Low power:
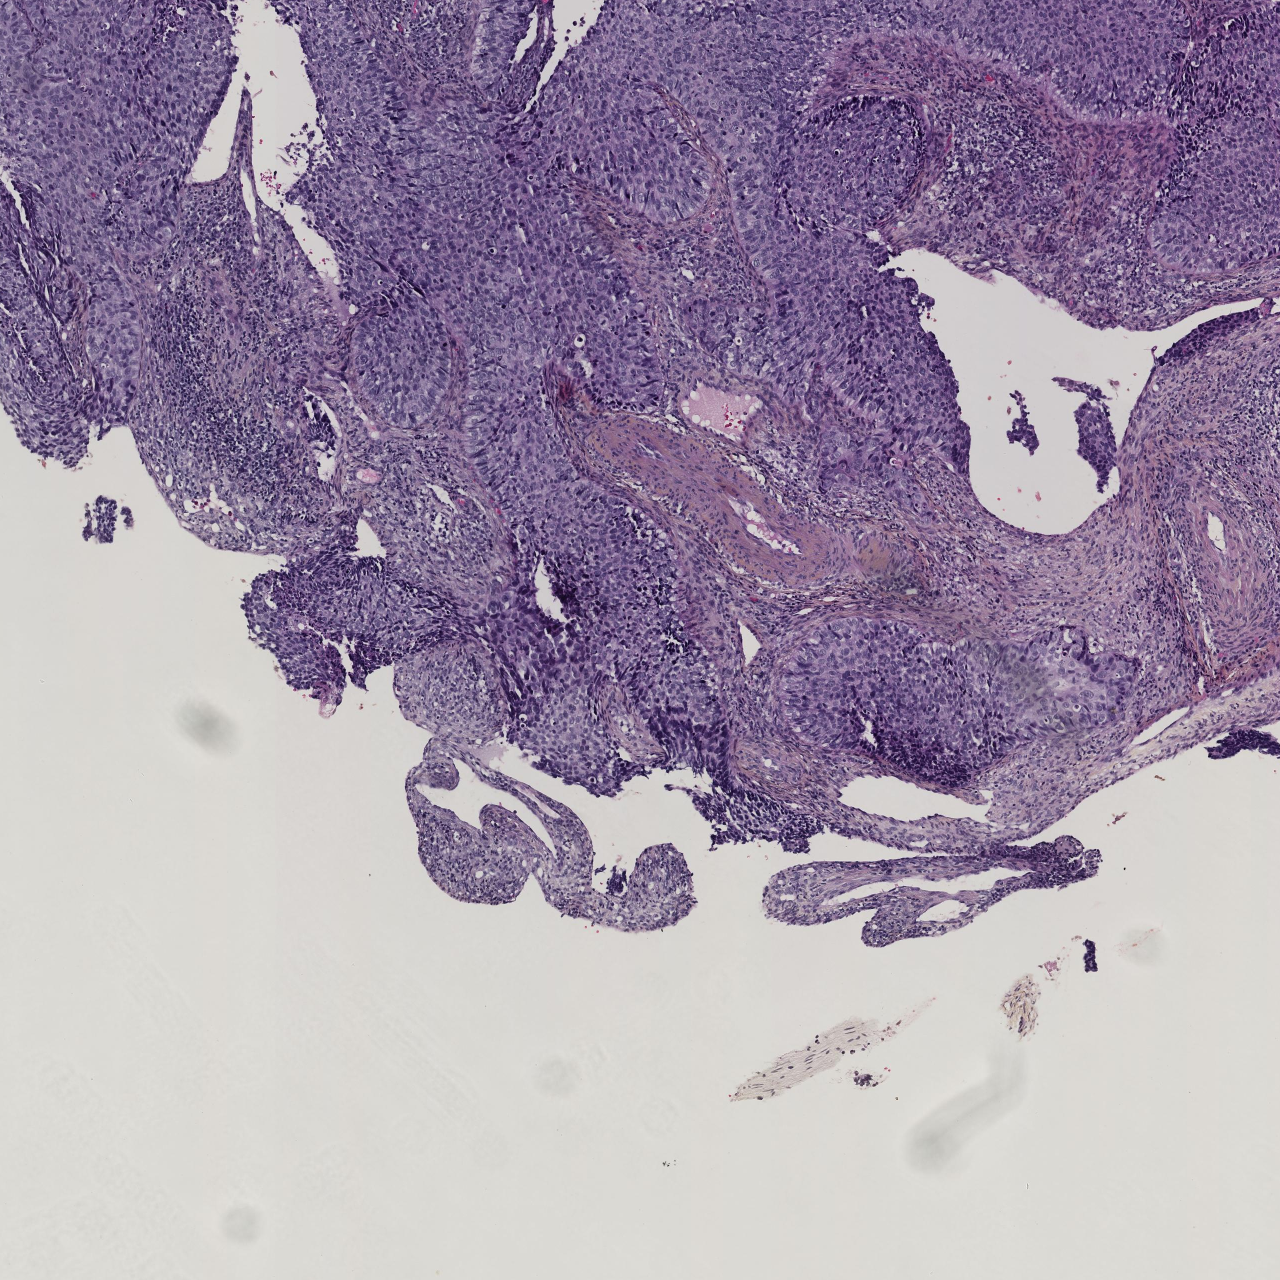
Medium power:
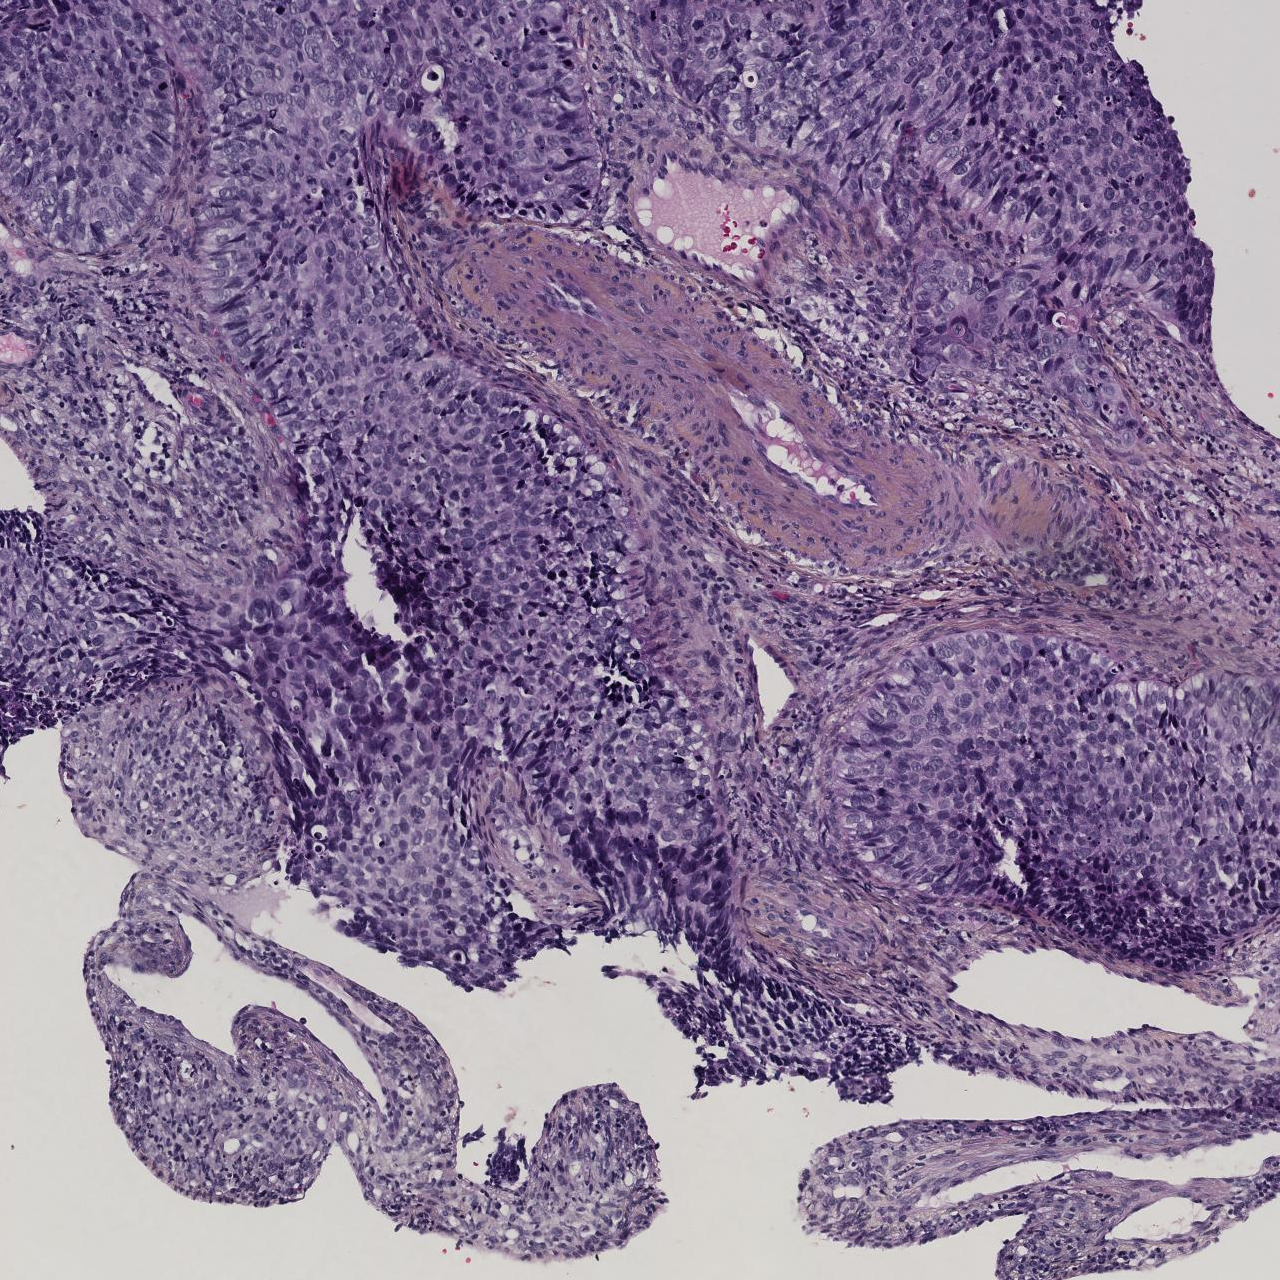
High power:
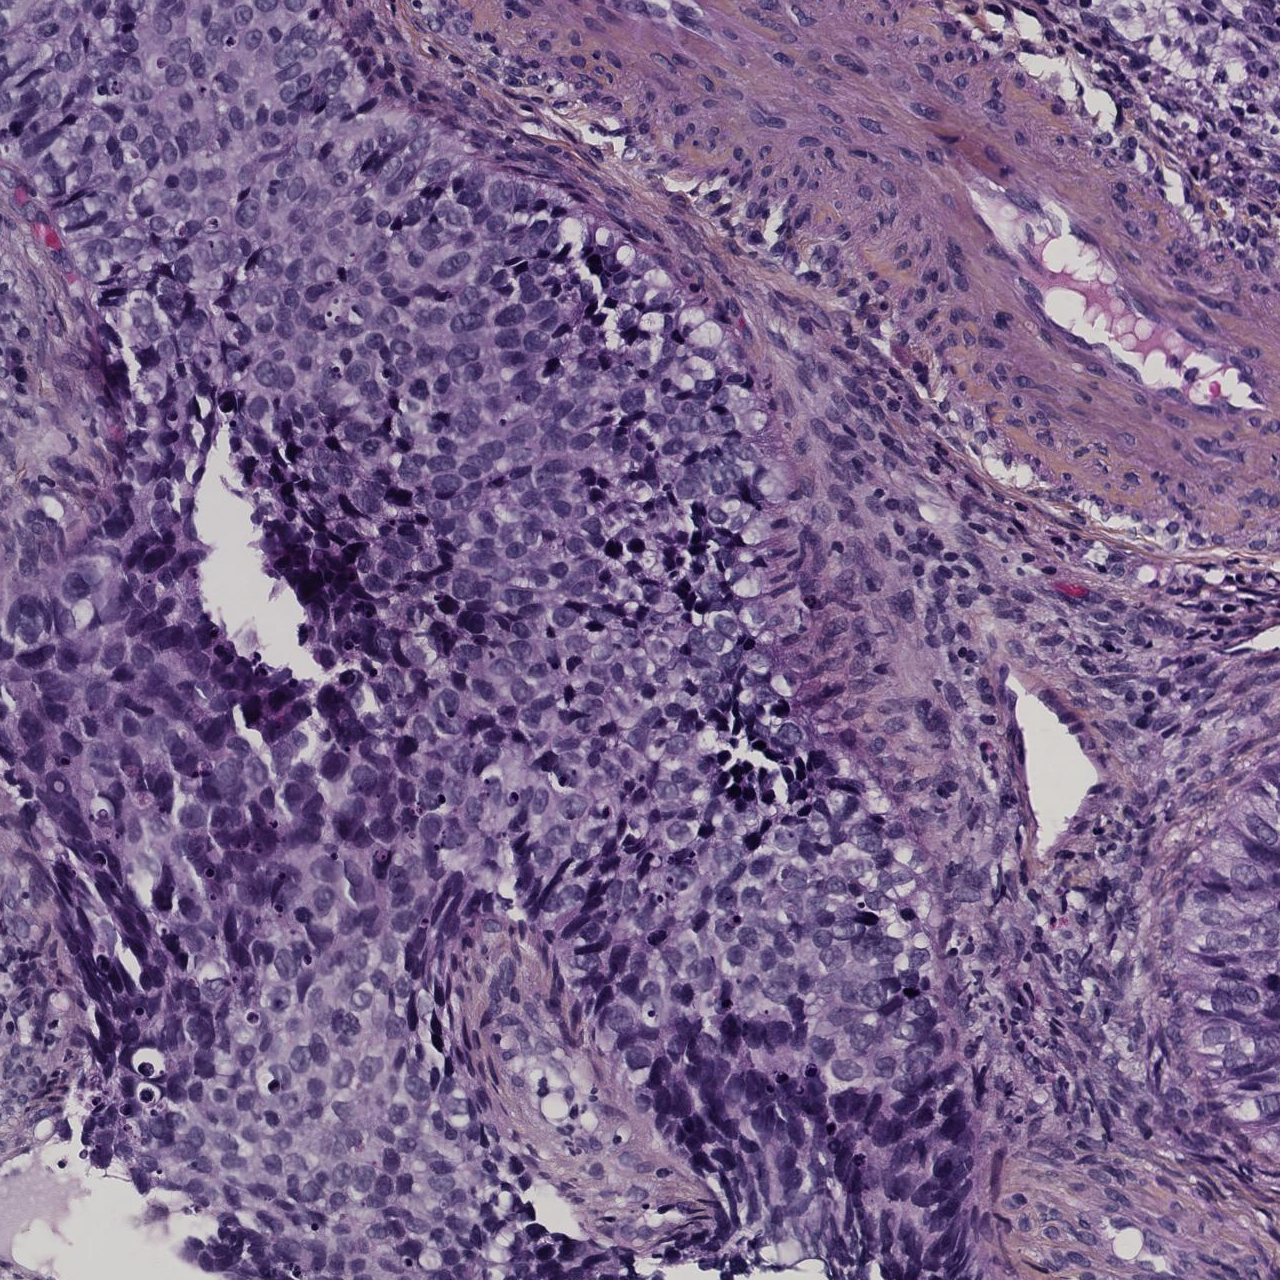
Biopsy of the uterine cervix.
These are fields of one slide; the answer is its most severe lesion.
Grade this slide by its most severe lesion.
Invasive squamous carcinoma.